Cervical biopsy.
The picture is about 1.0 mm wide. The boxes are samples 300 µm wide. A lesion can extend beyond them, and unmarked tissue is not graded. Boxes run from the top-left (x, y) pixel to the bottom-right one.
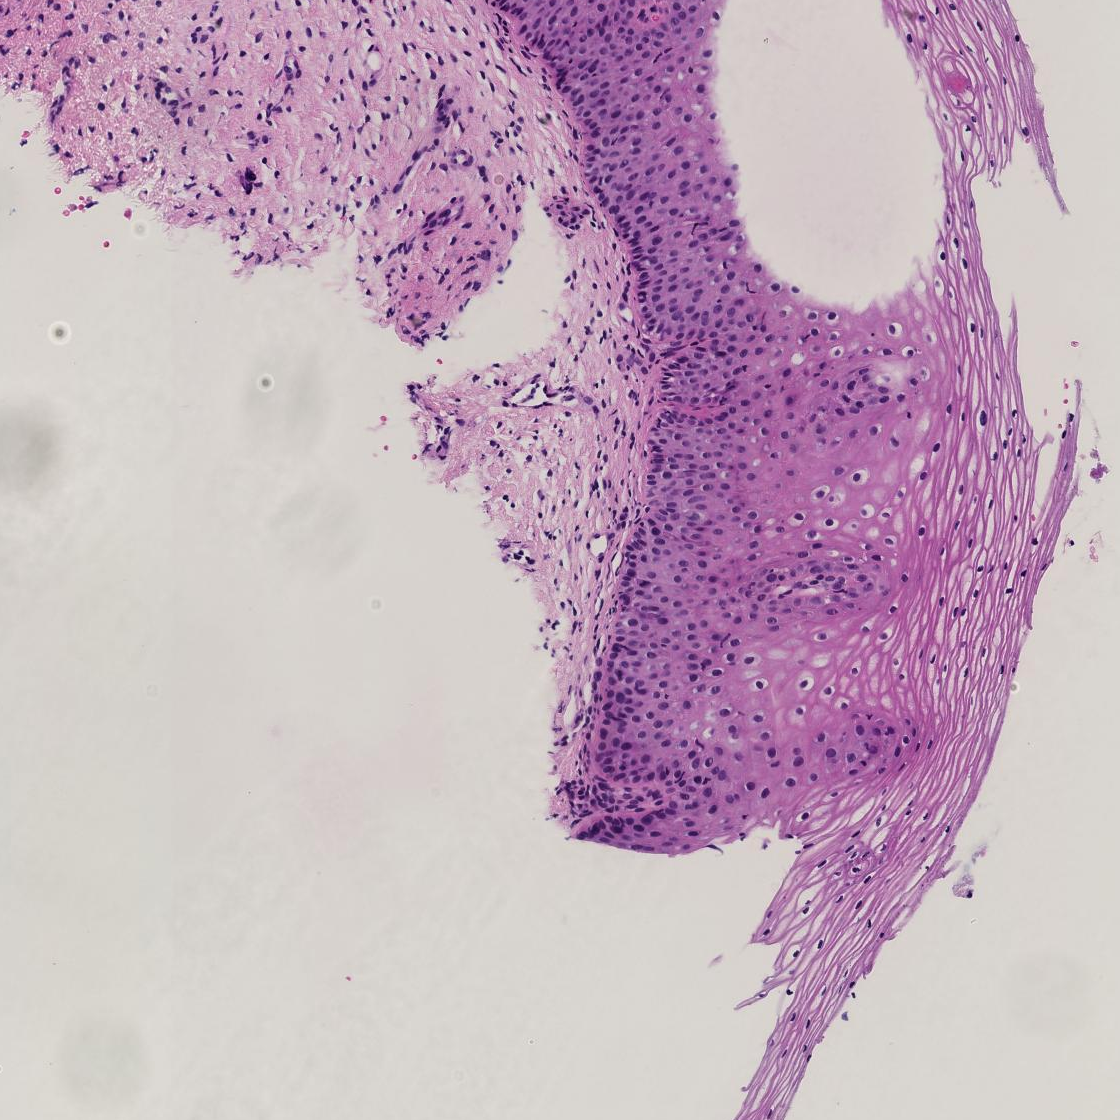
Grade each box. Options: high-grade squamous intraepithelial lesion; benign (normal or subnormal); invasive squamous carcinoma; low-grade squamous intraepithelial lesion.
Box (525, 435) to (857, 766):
Benign (normal or subnormal).